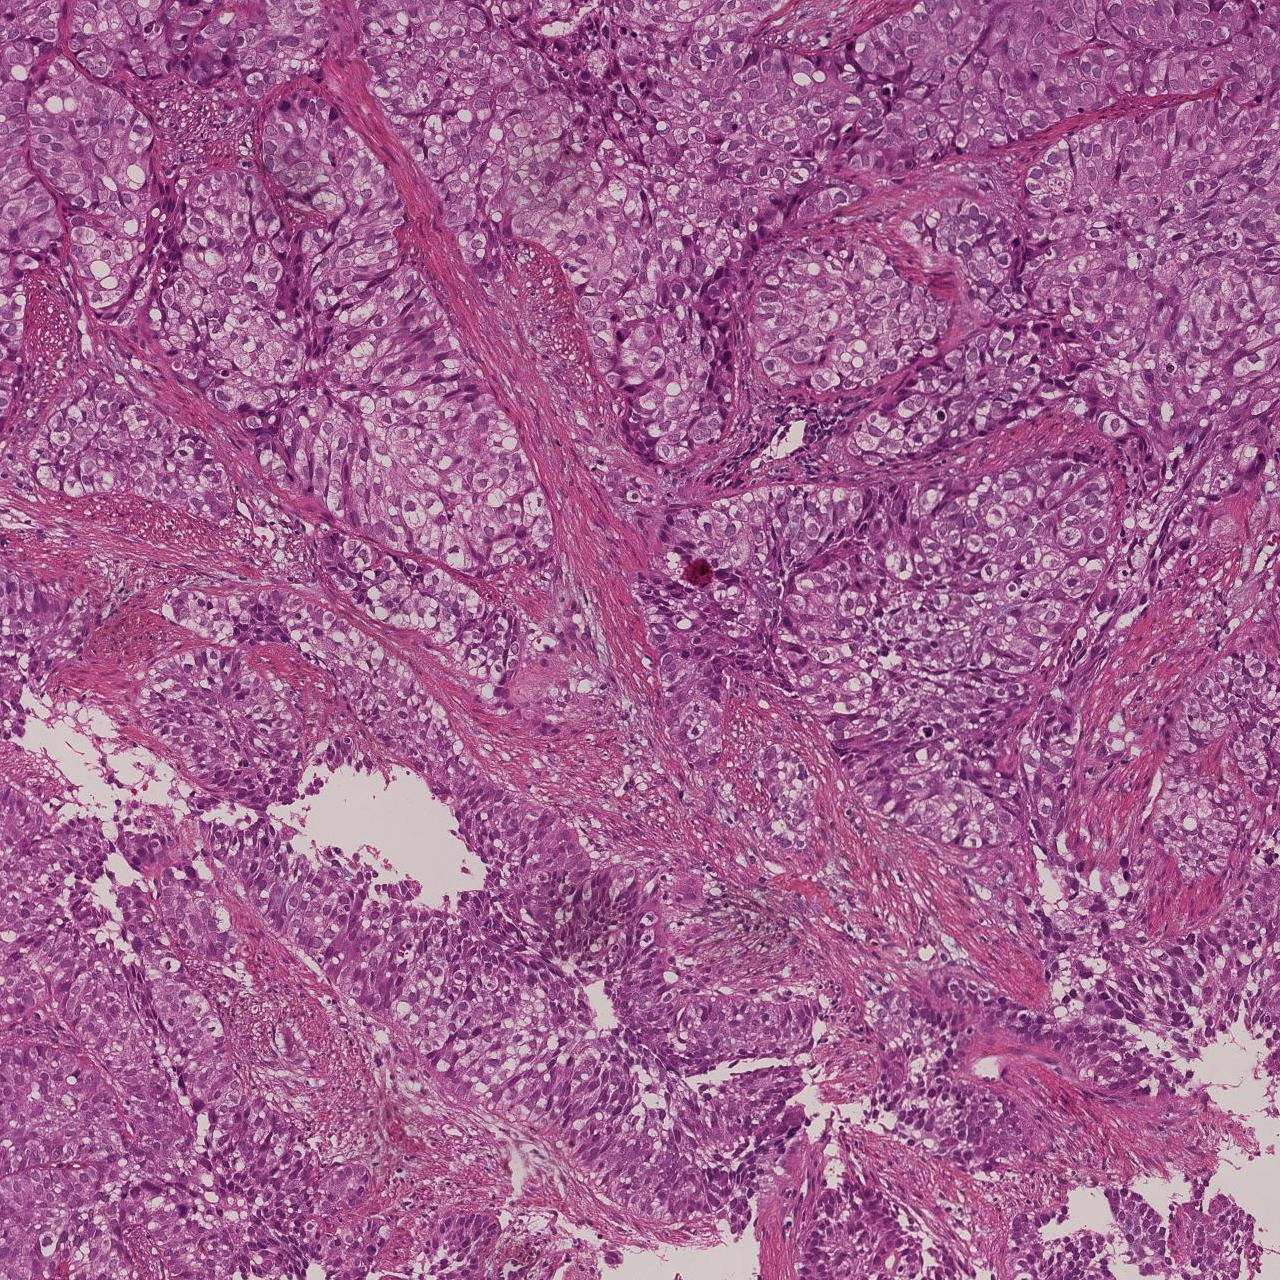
Cervical biopsy.
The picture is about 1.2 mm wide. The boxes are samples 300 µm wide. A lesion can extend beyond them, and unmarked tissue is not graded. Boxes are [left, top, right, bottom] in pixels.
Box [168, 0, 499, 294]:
Invasive cancer (squamous carcinoma).
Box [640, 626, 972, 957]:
Invasive cancer (squamous carcinoma).
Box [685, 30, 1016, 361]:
Invasive cancer (squamous carcinoma).